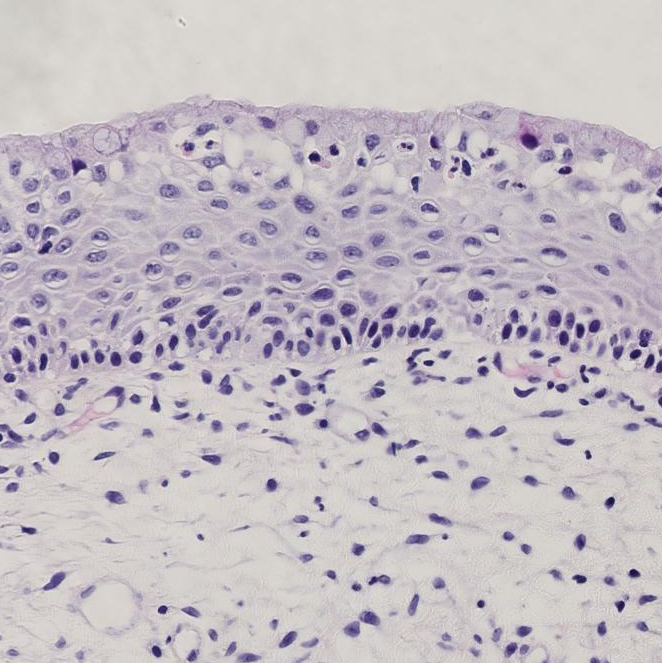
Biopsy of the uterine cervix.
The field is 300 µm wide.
Benign (normal or subnormal).